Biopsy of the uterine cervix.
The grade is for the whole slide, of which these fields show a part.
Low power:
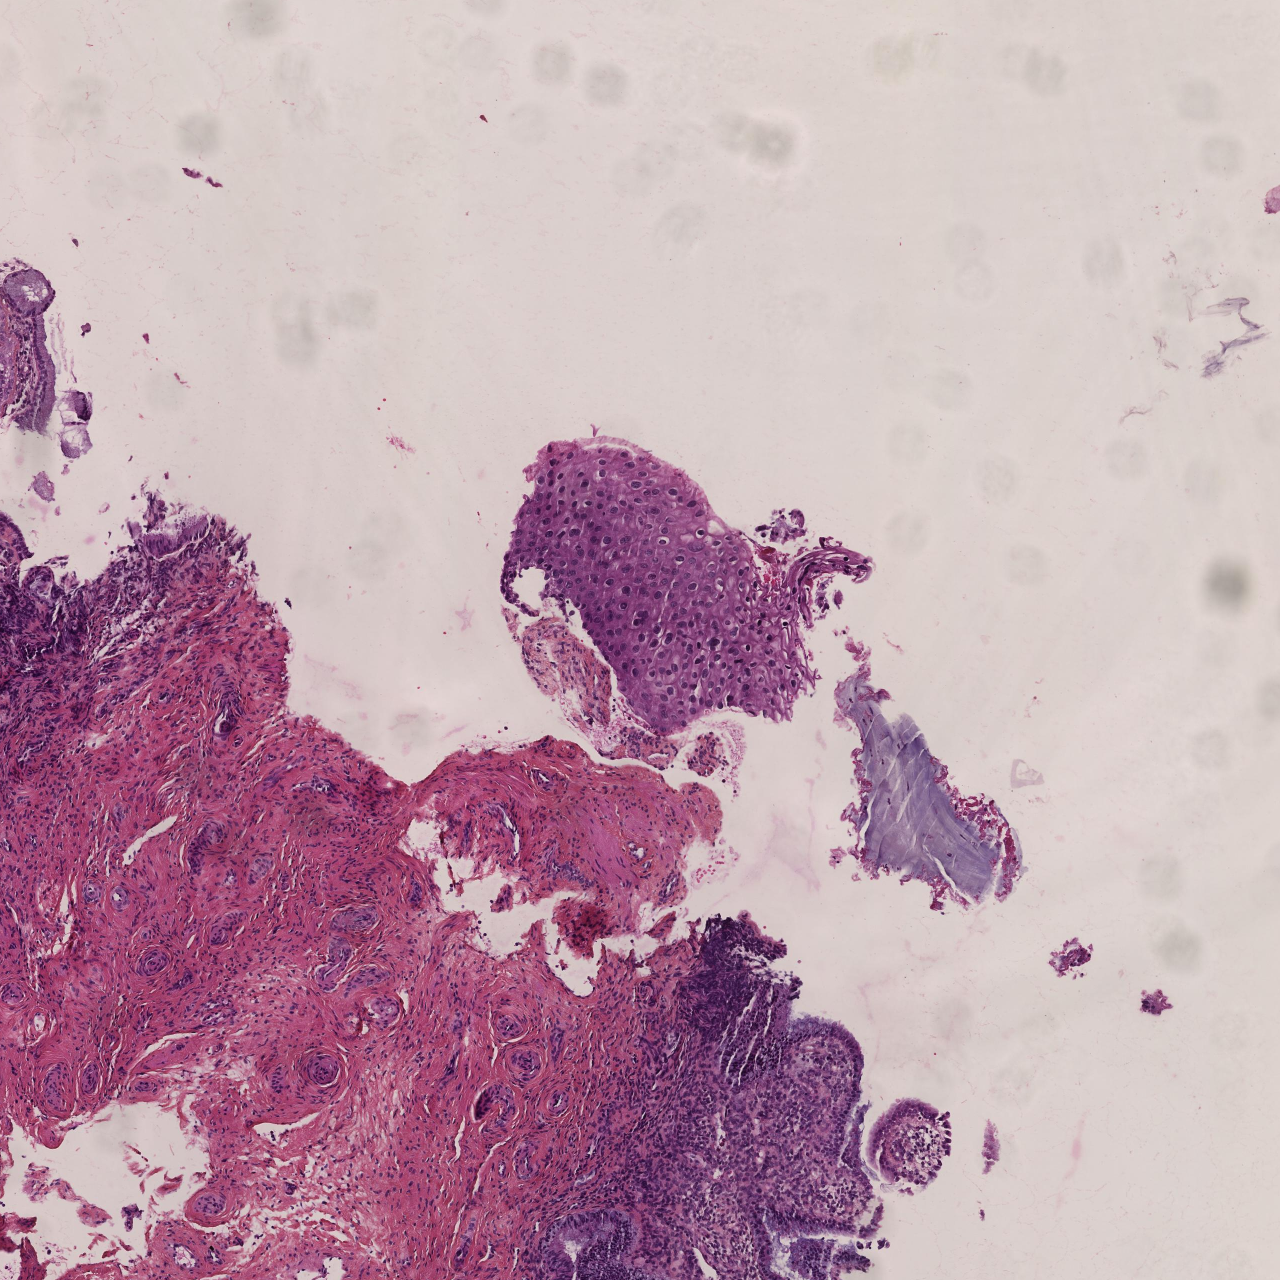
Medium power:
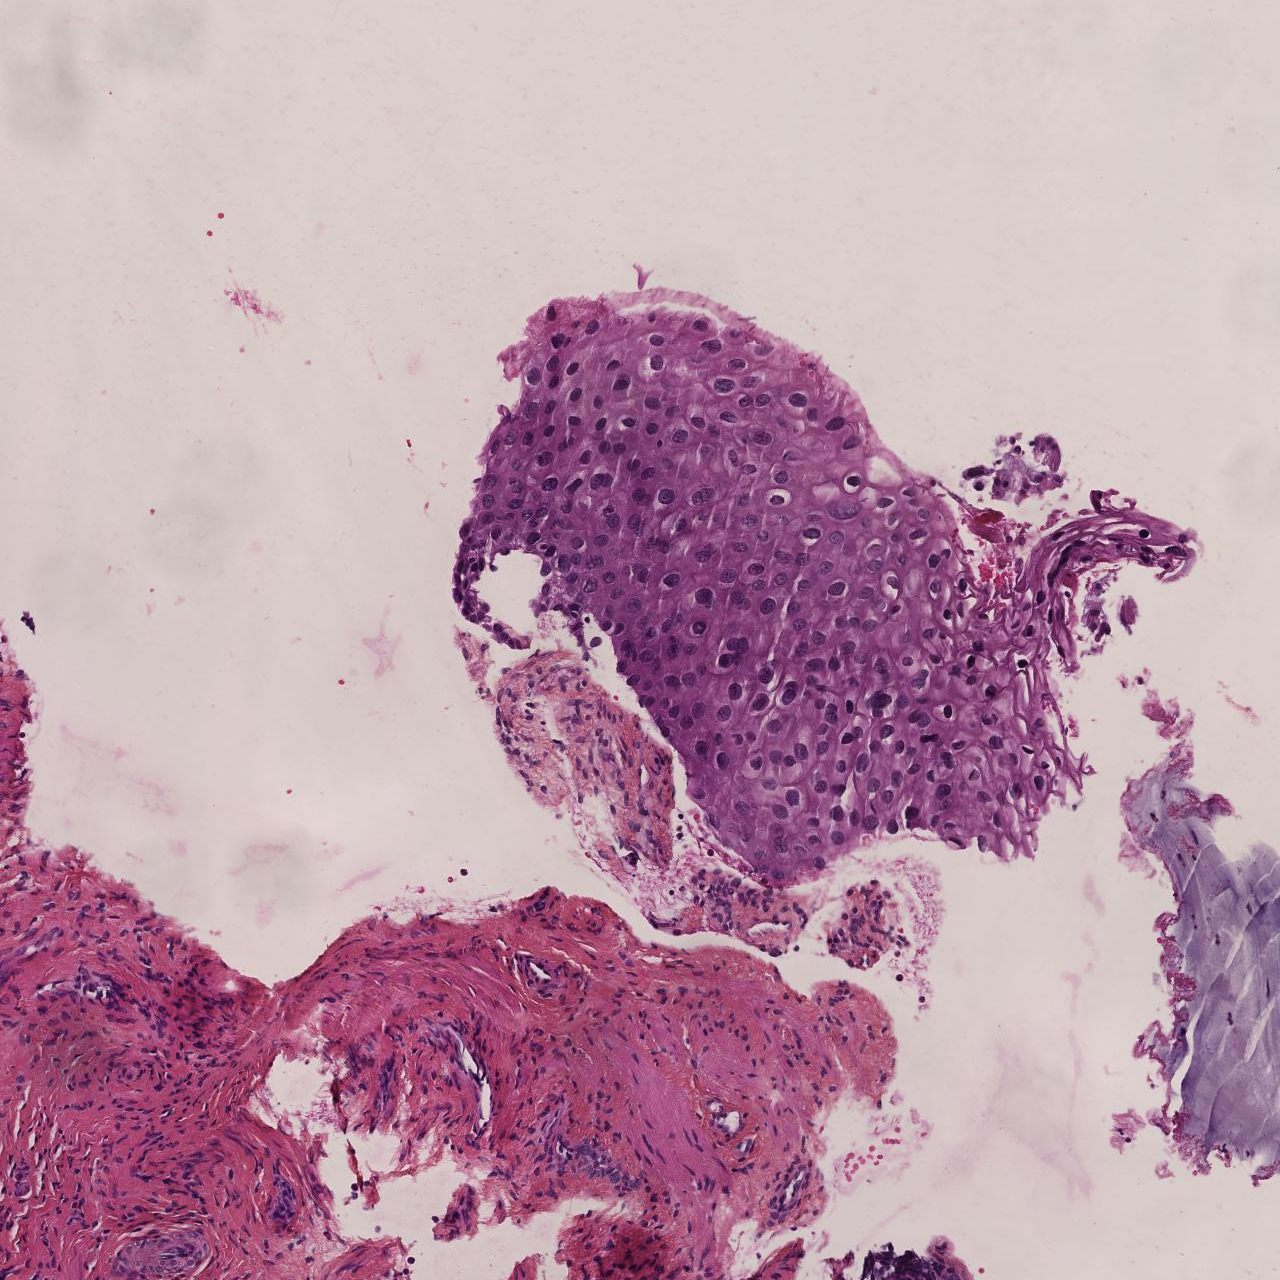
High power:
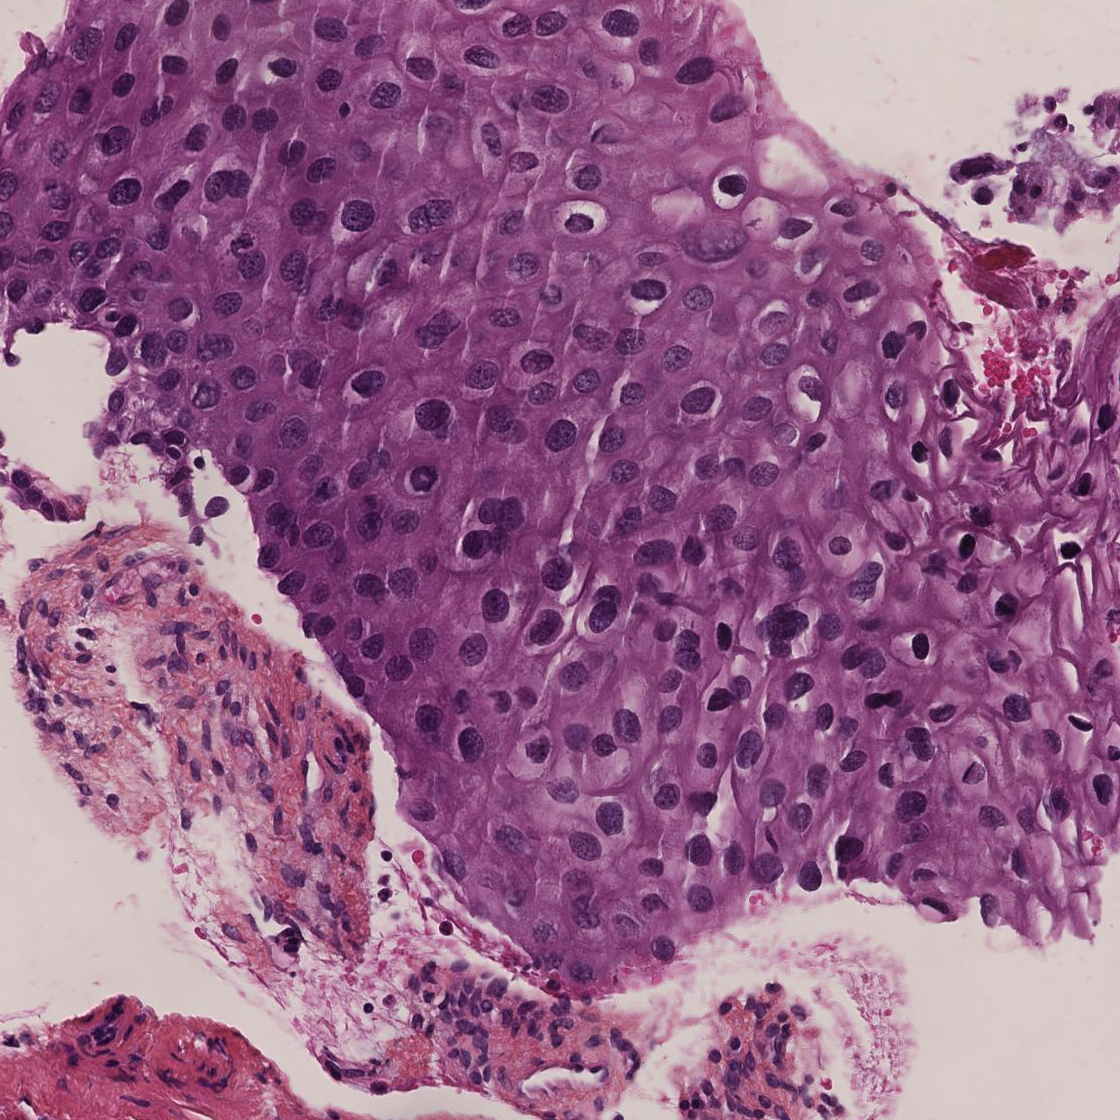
Slide grade: LSIL (low-grade squamous intraepithelial lesion).